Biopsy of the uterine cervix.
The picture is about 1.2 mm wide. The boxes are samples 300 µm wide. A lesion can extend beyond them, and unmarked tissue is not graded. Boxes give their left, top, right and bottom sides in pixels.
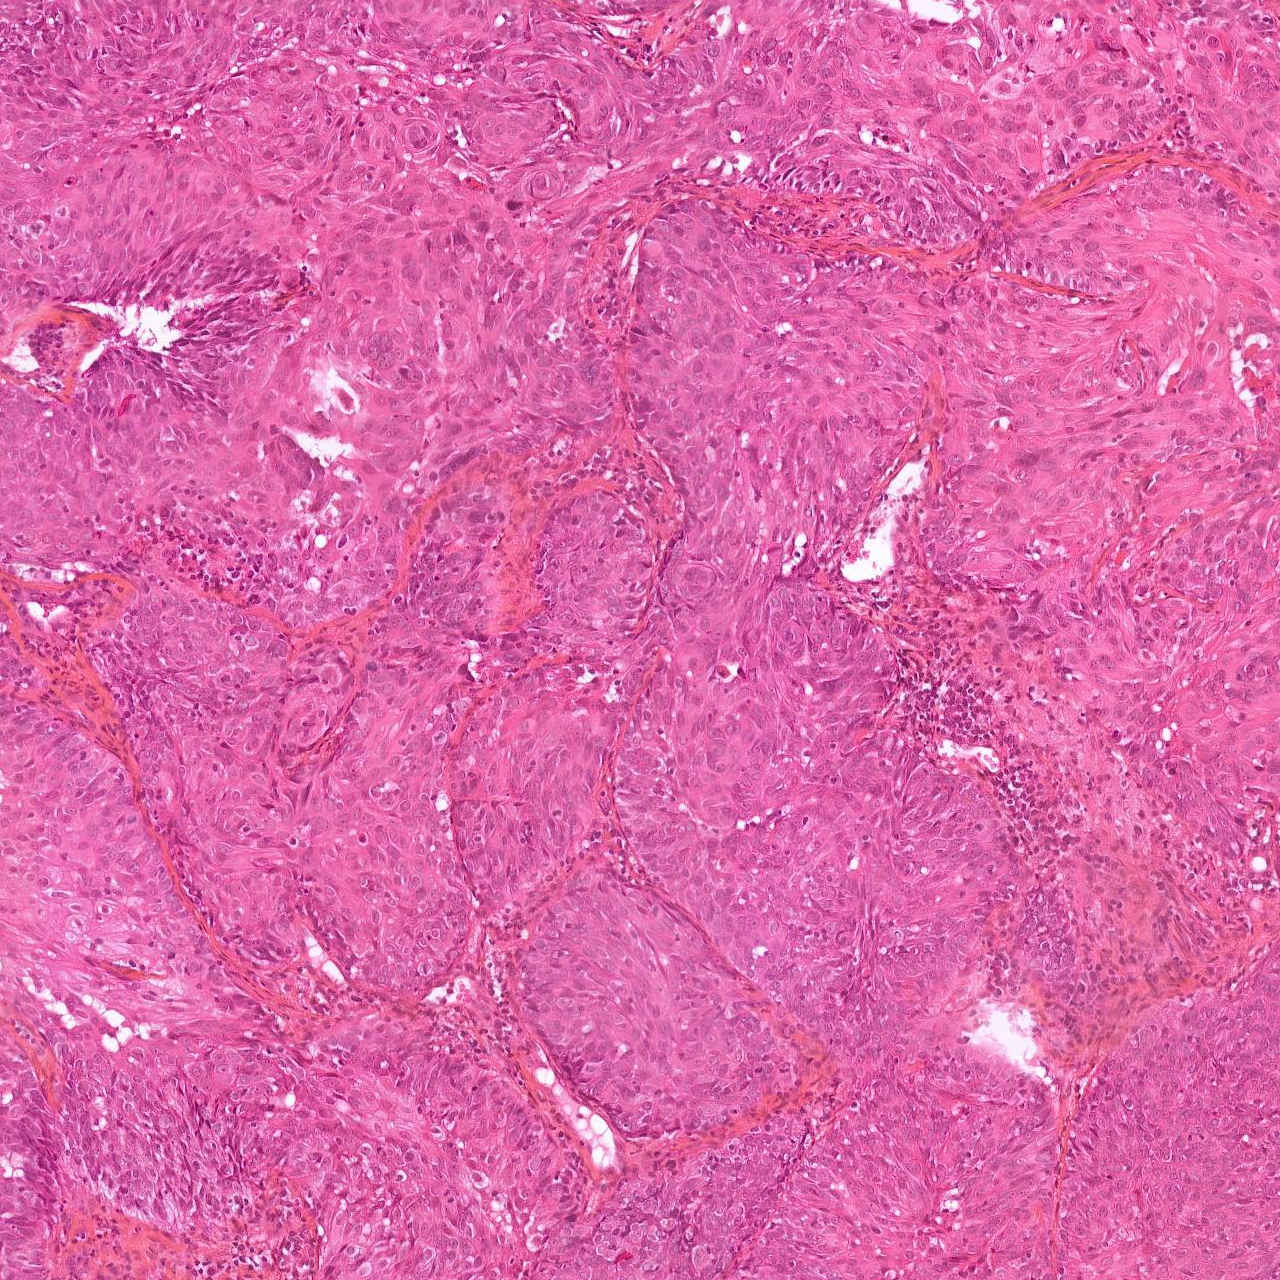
Invasive cancer (squamous carcinoma): left=183, top=504, right=492, bottom=814; left=953, top=581, right=1262, bottom=891